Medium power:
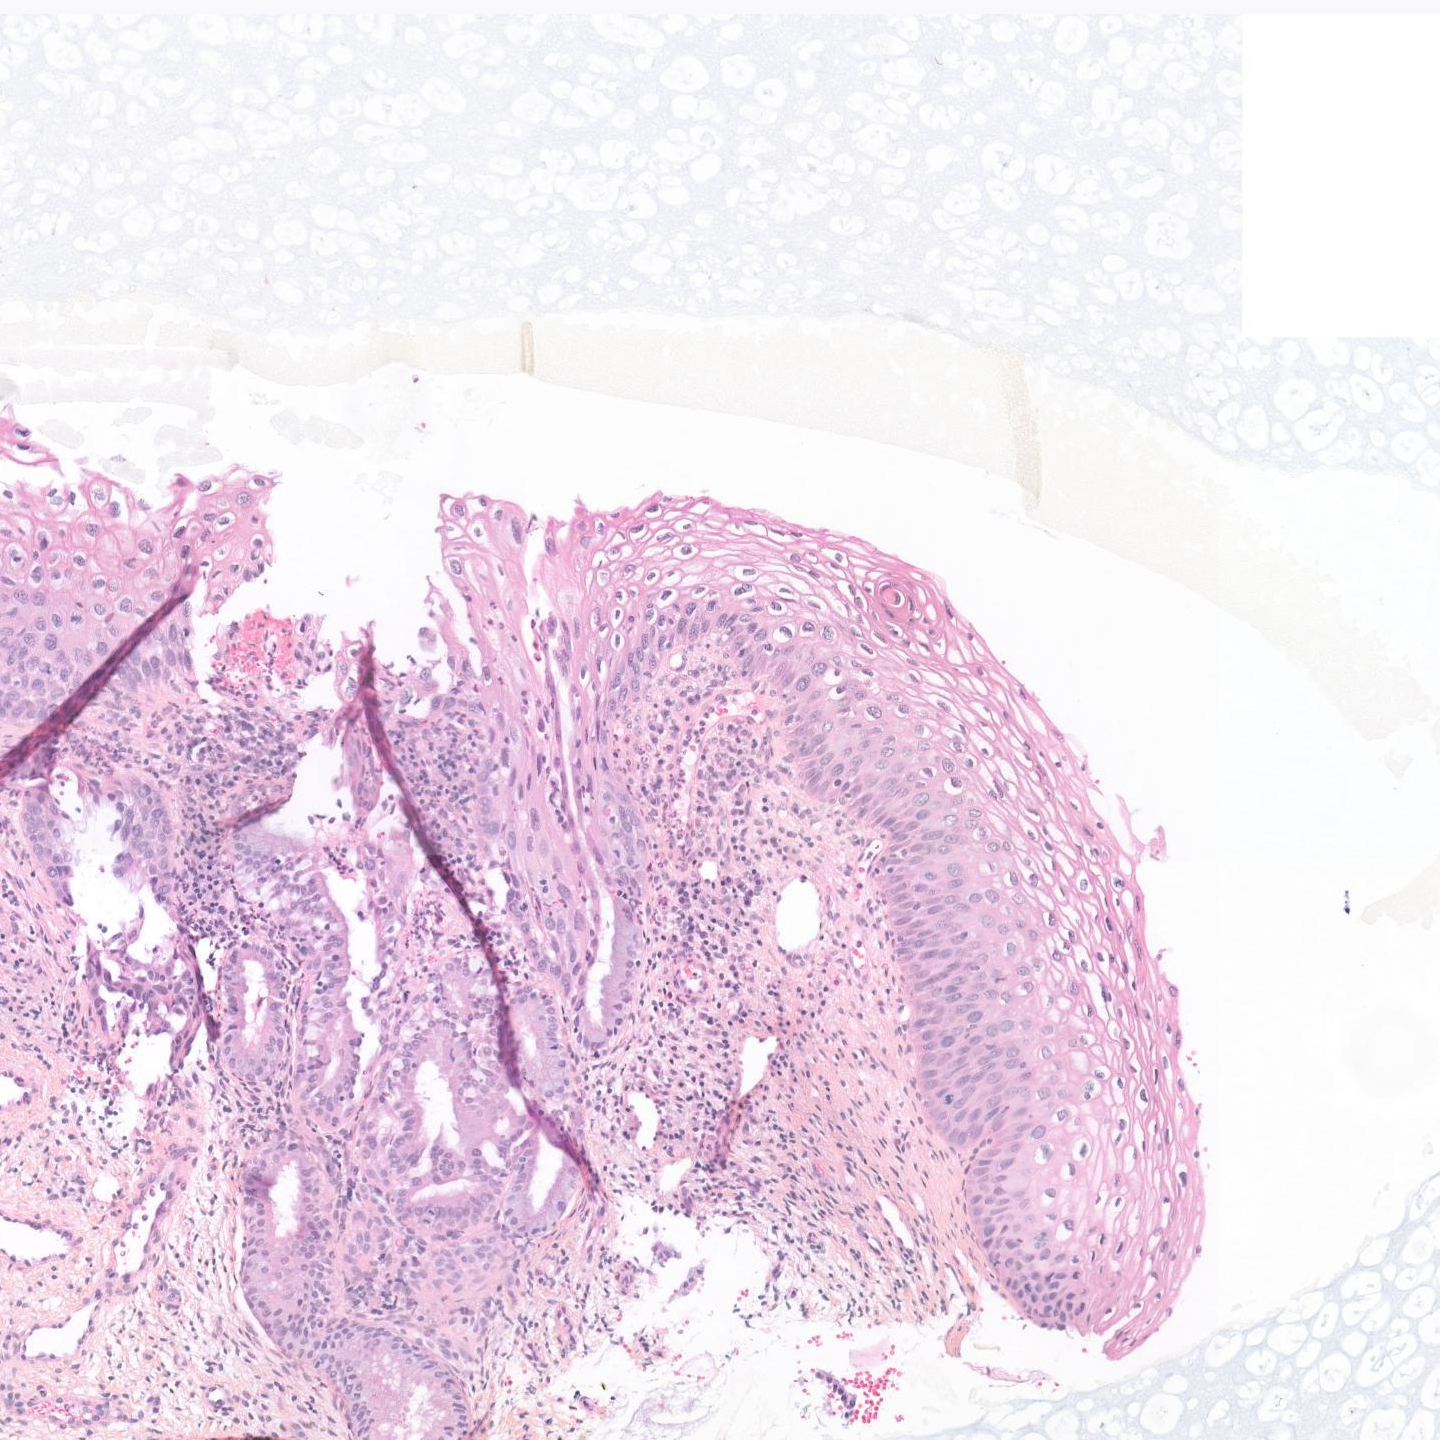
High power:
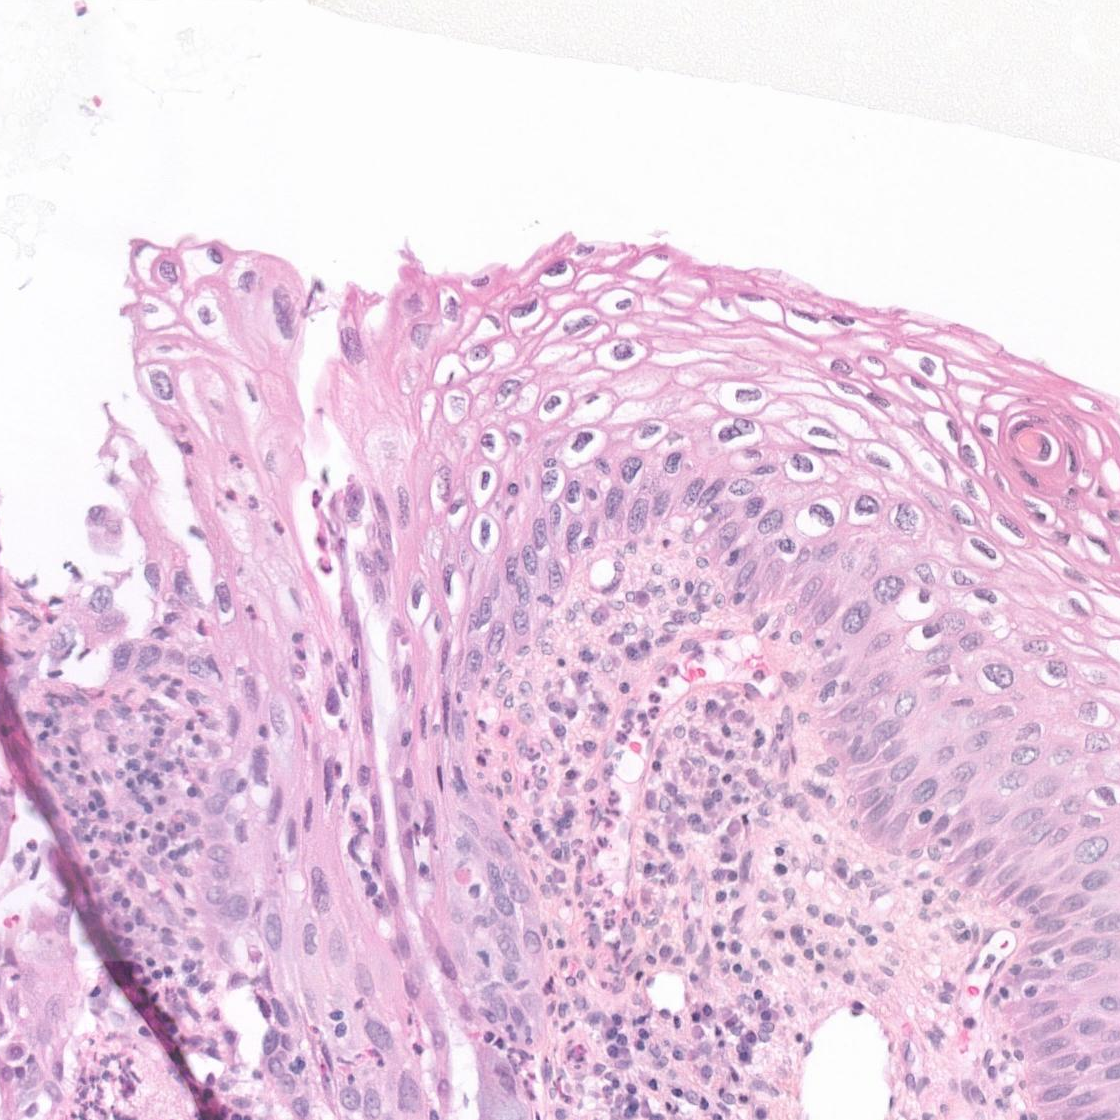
Biopsy of the uterine cervix.
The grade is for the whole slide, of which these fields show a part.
Slide grade: low-grade squamous intraepithelial lesion.